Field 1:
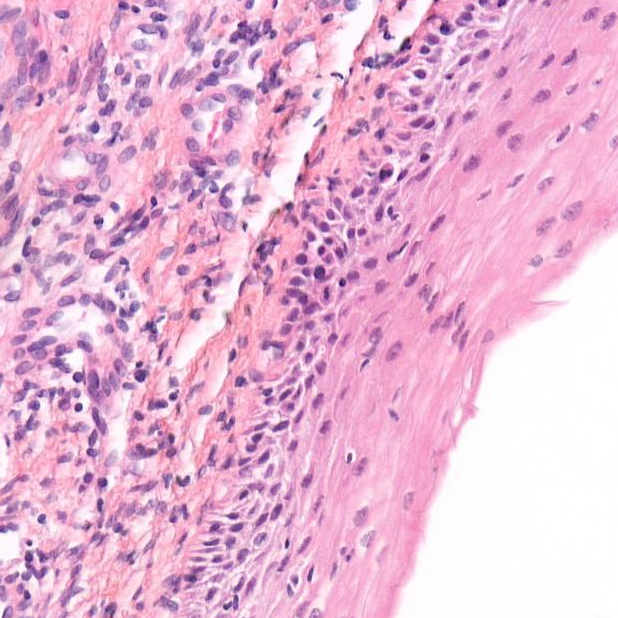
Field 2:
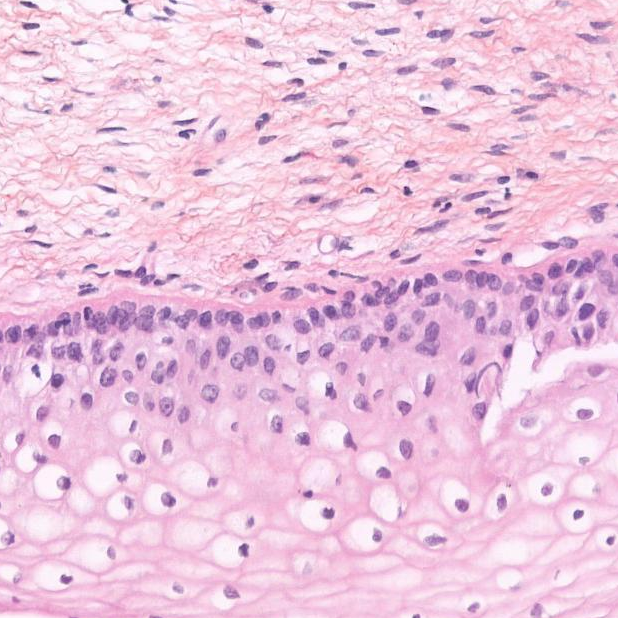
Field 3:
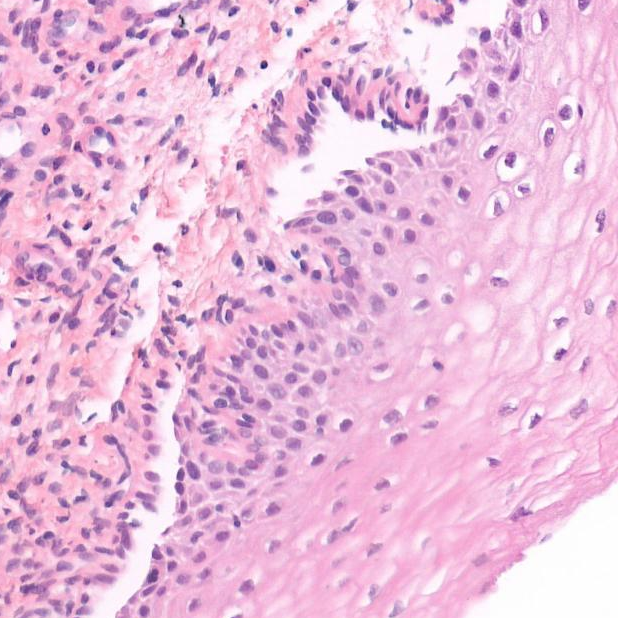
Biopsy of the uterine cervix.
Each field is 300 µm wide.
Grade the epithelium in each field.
Field 1: benign.
Field 2: benign.
Field 3: benign.